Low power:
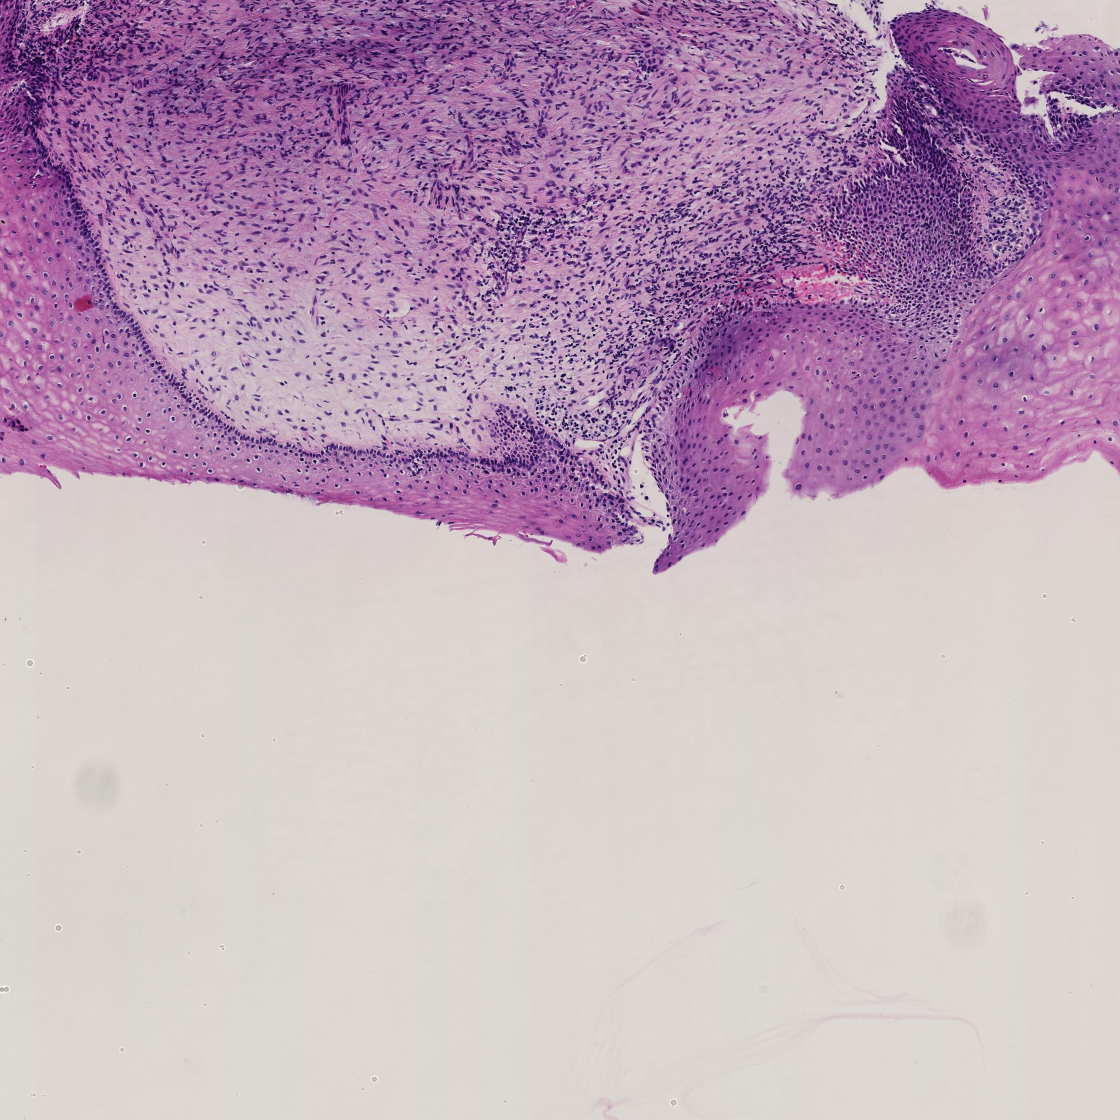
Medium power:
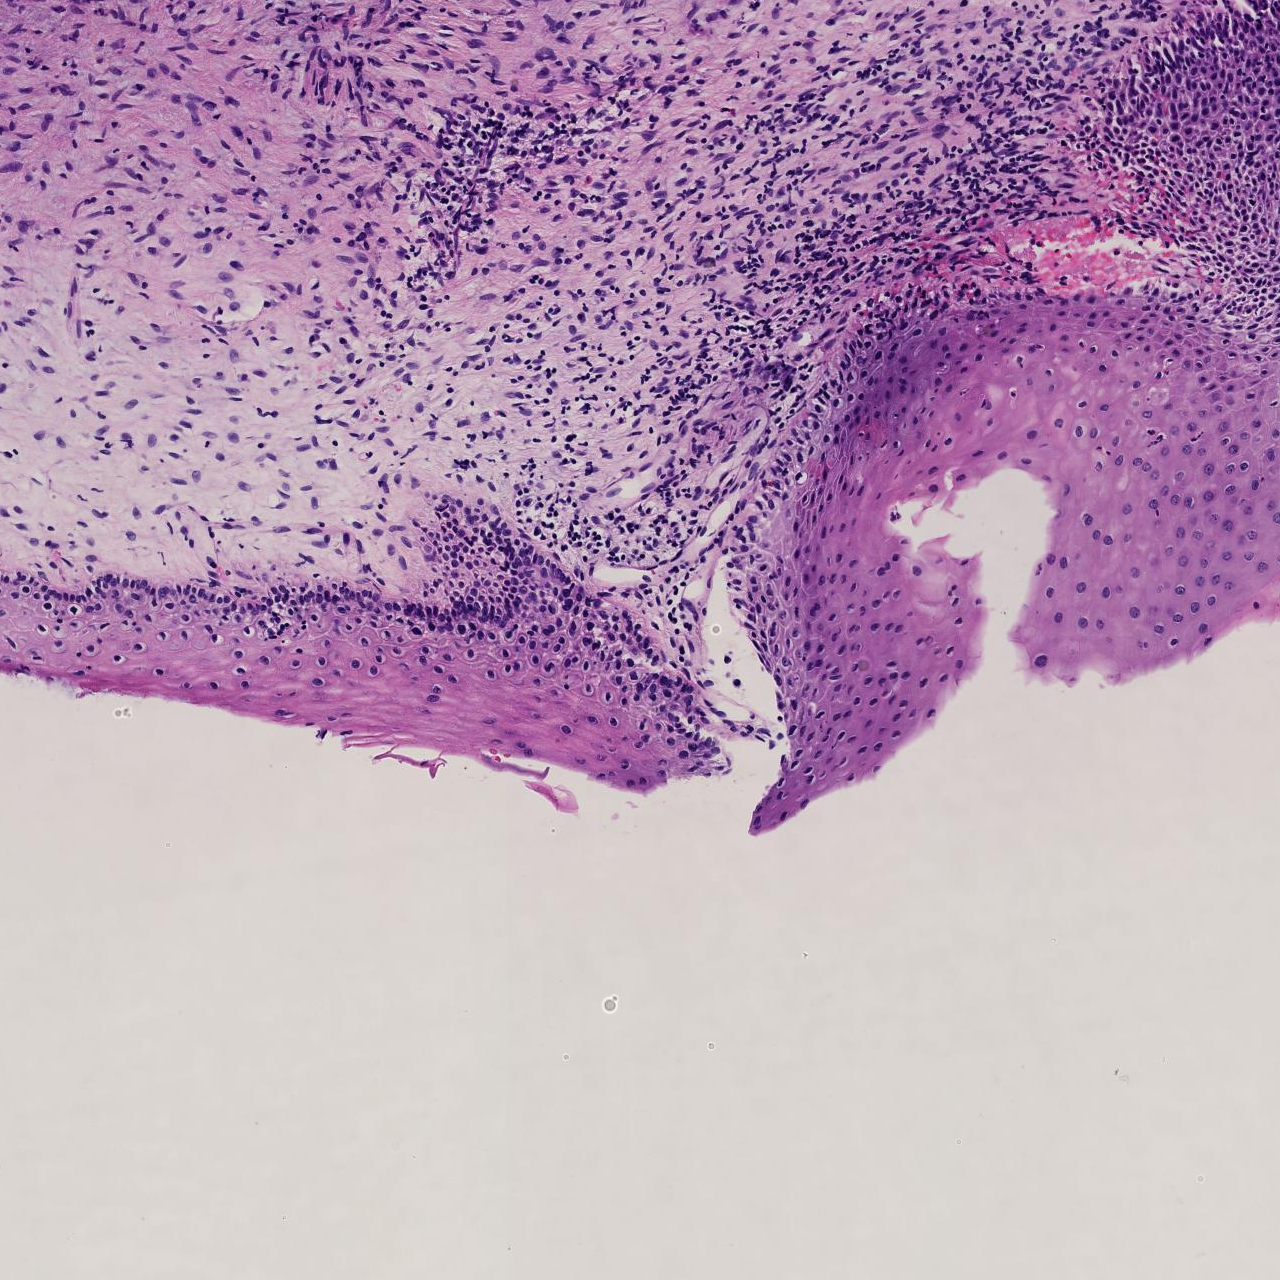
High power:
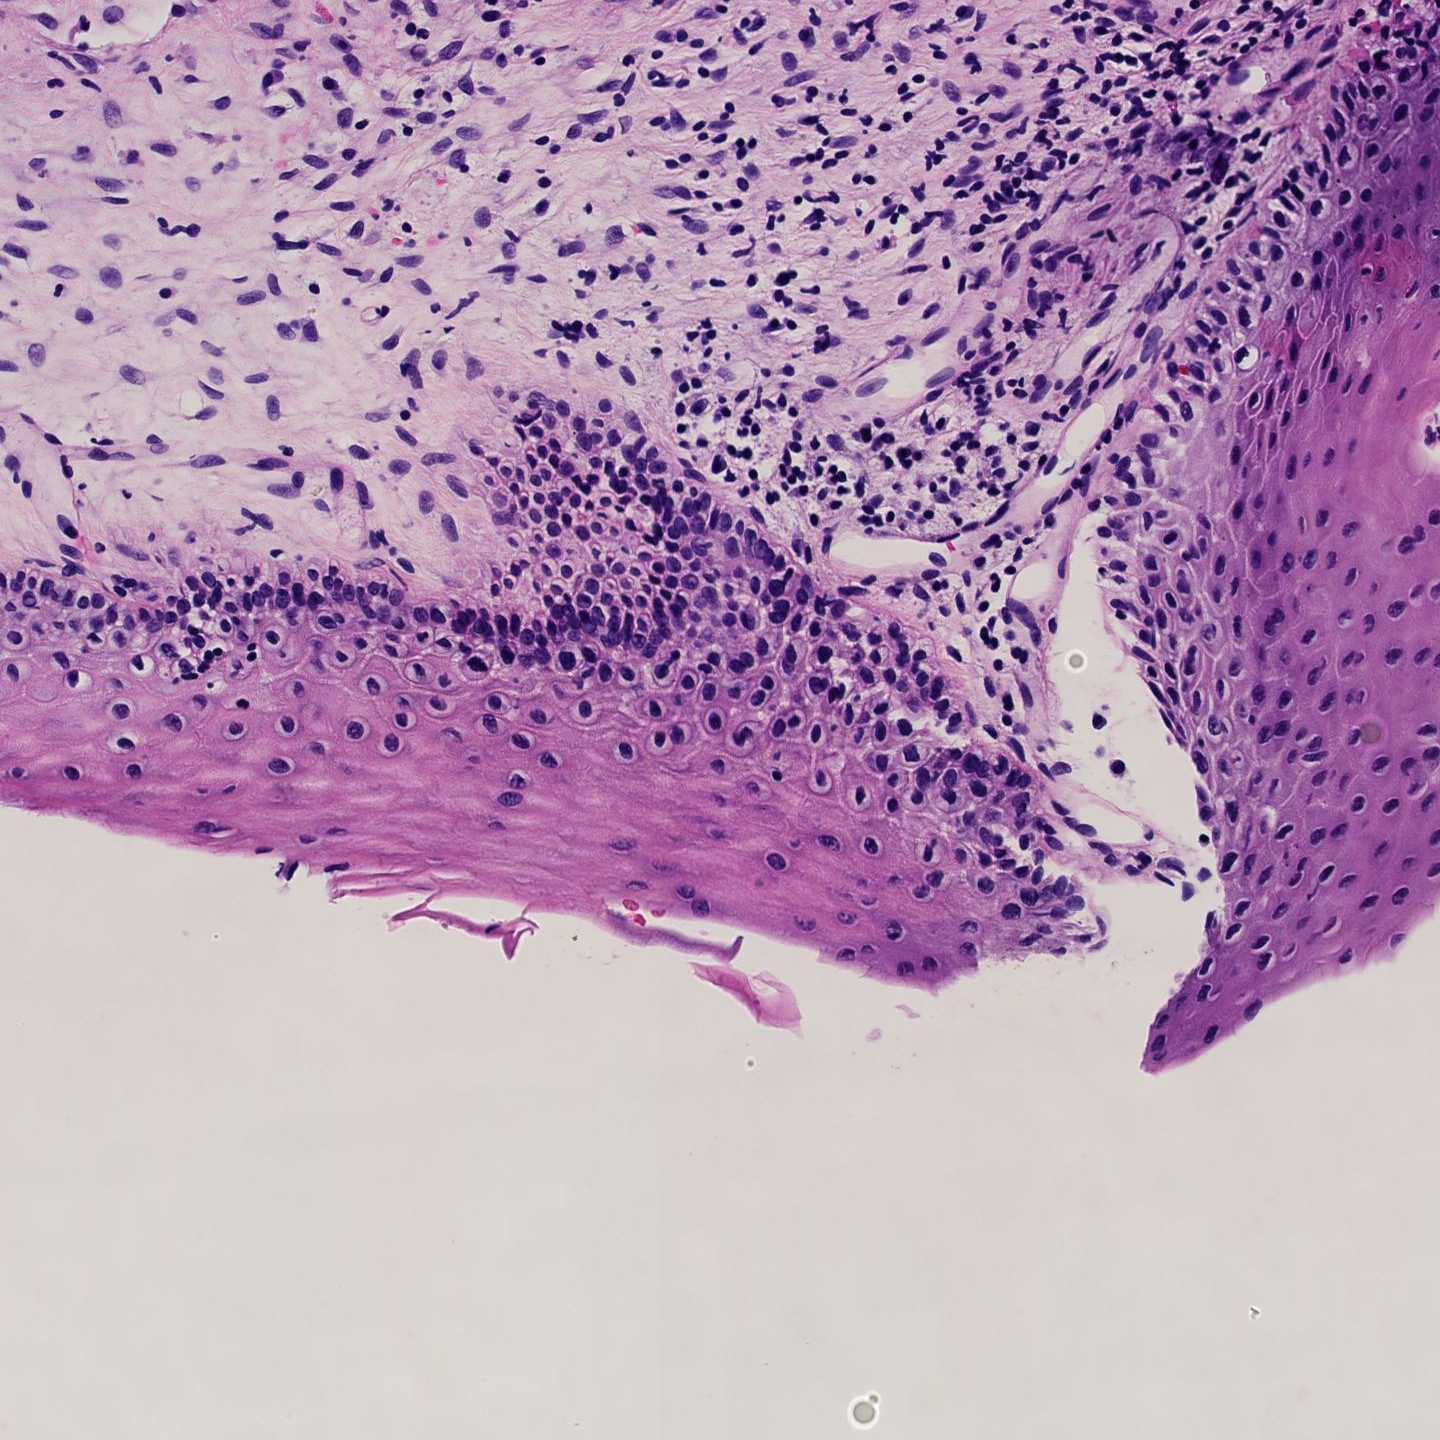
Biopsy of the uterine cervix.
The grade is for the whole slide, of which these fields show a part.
Slide grade: benign.